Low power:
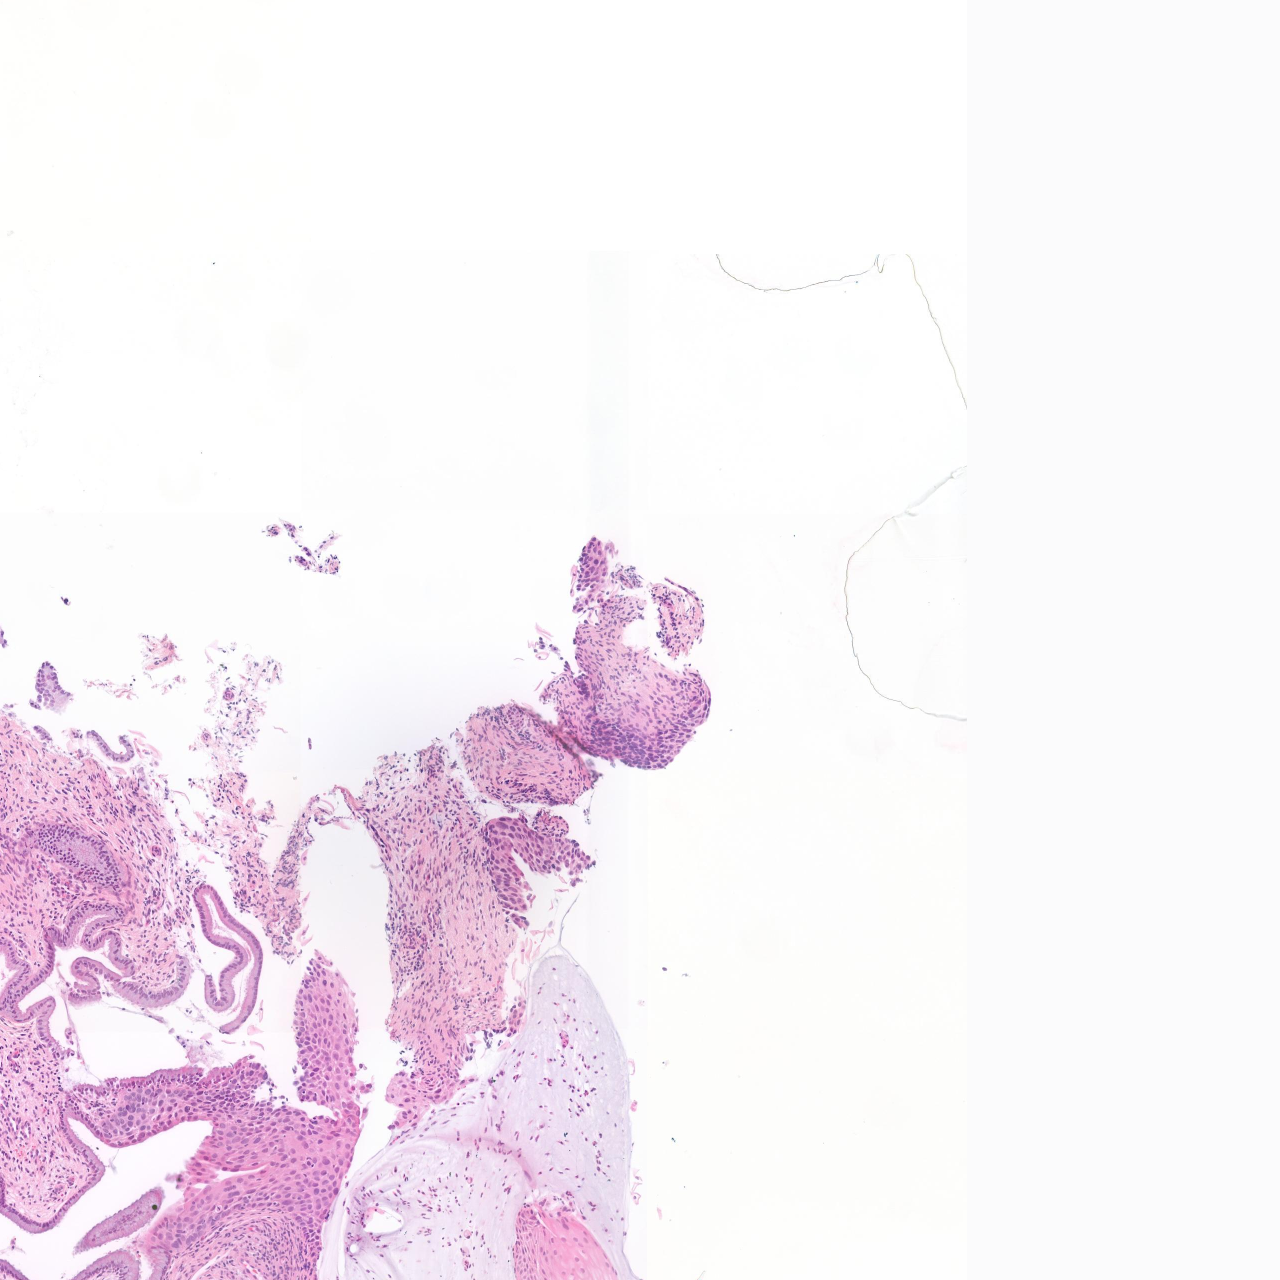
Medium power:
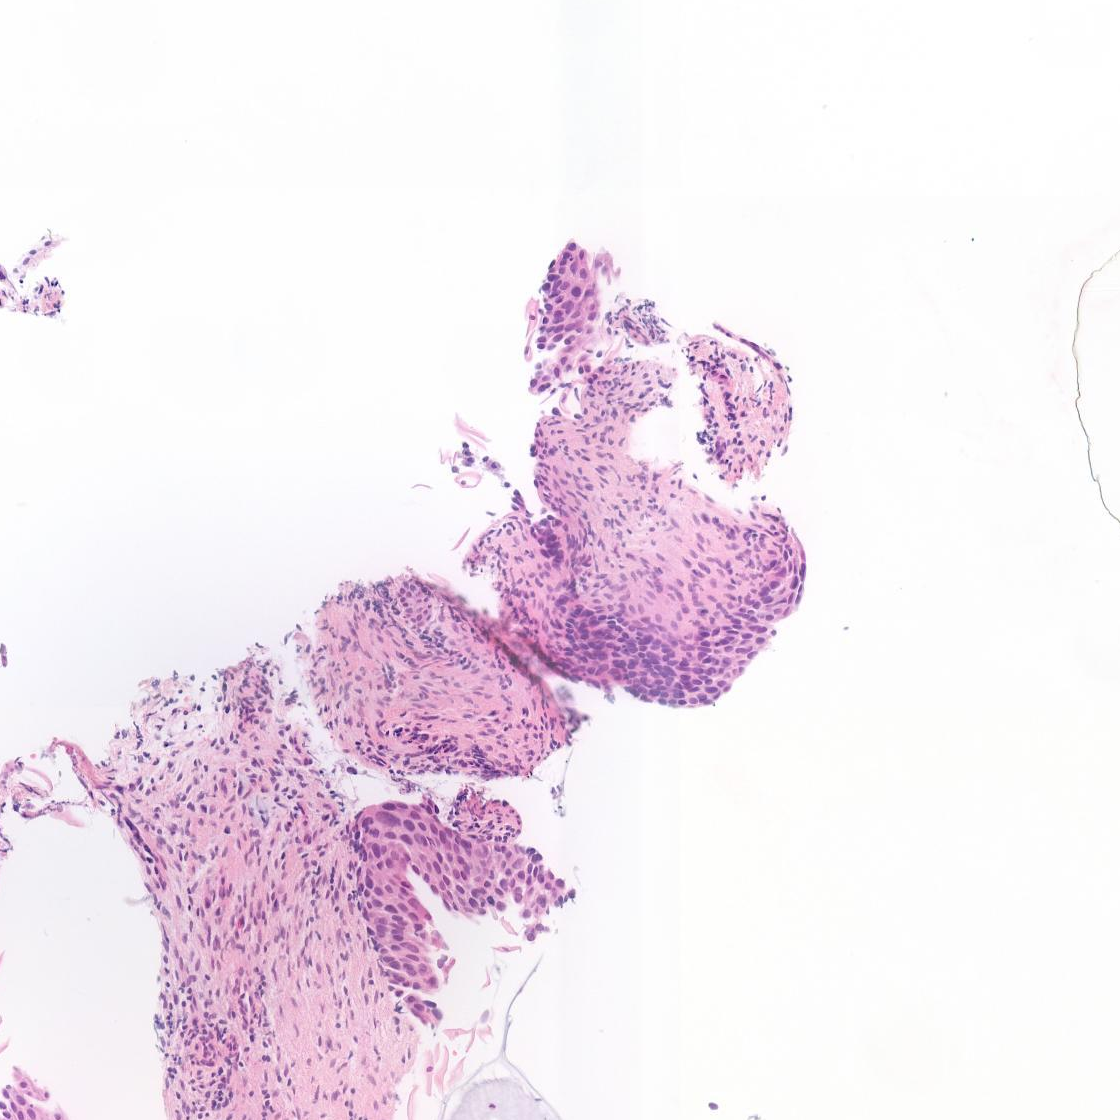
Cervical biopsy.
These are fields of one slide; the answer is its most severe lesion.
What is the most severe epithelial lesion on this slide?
Slide grade: high-grade squamous intraepithelial lesion.